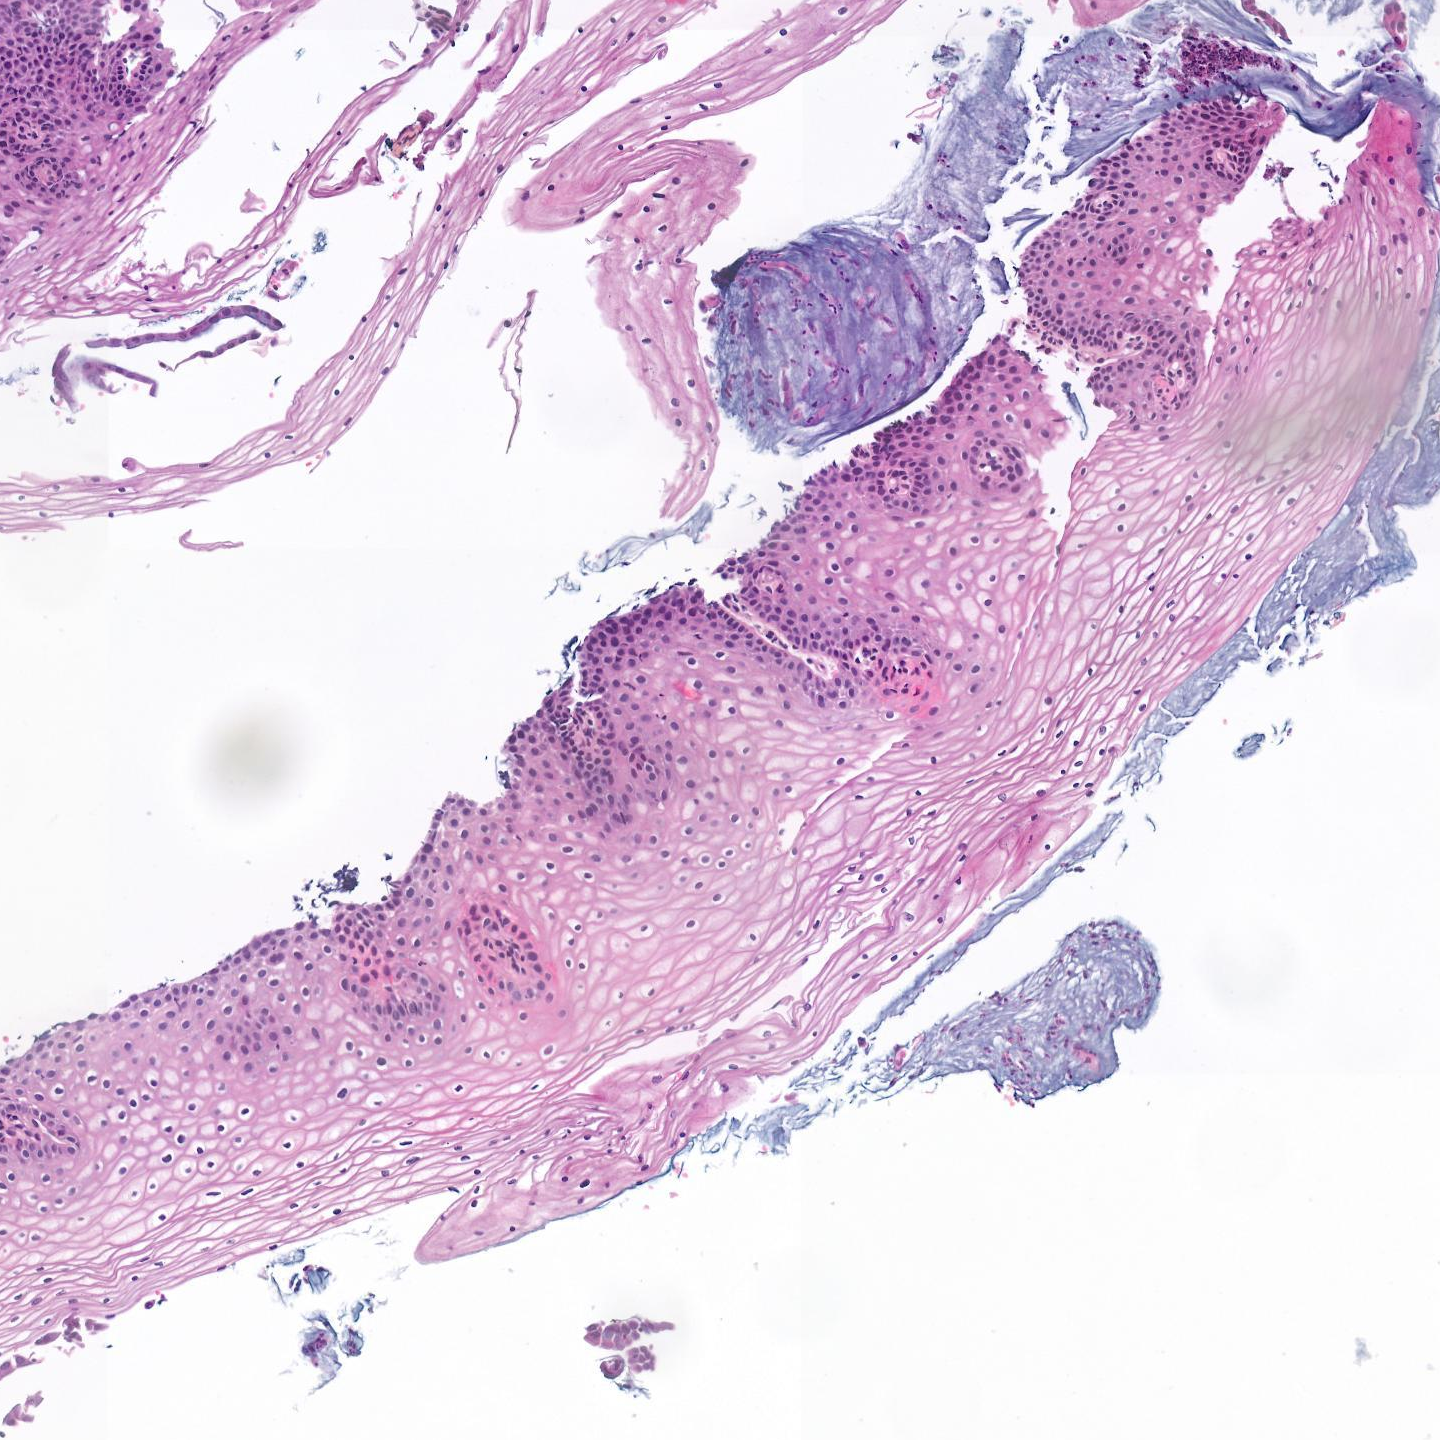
Cervical biopsy.
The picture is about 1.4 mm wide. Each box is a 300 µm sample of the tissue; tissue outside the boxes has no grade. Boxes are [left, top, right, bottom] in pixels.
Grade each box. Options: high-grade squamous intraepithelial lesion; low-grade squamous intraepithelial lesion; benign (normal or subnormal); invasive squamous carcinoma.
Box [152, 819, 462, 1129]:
Benign (normal or subnormal).
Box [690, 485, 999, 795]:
Benign (normal or subnormal).